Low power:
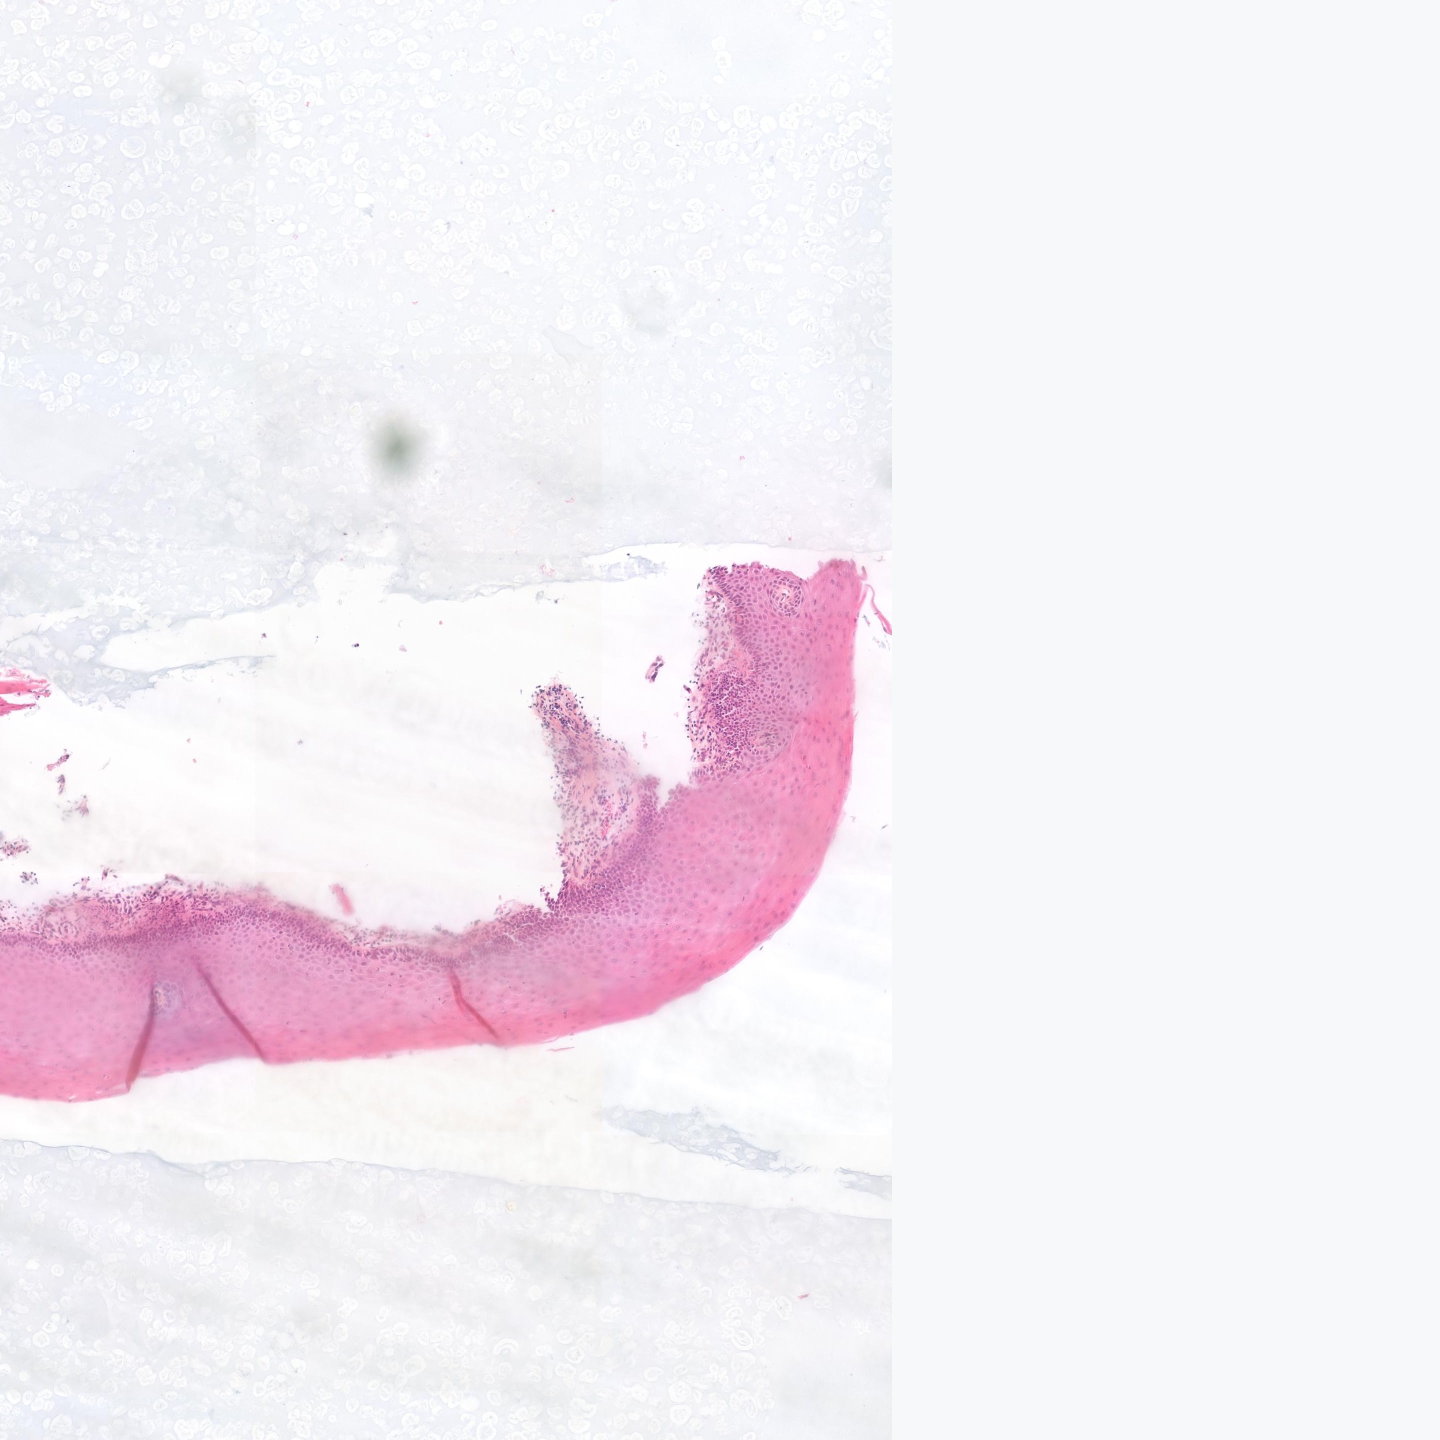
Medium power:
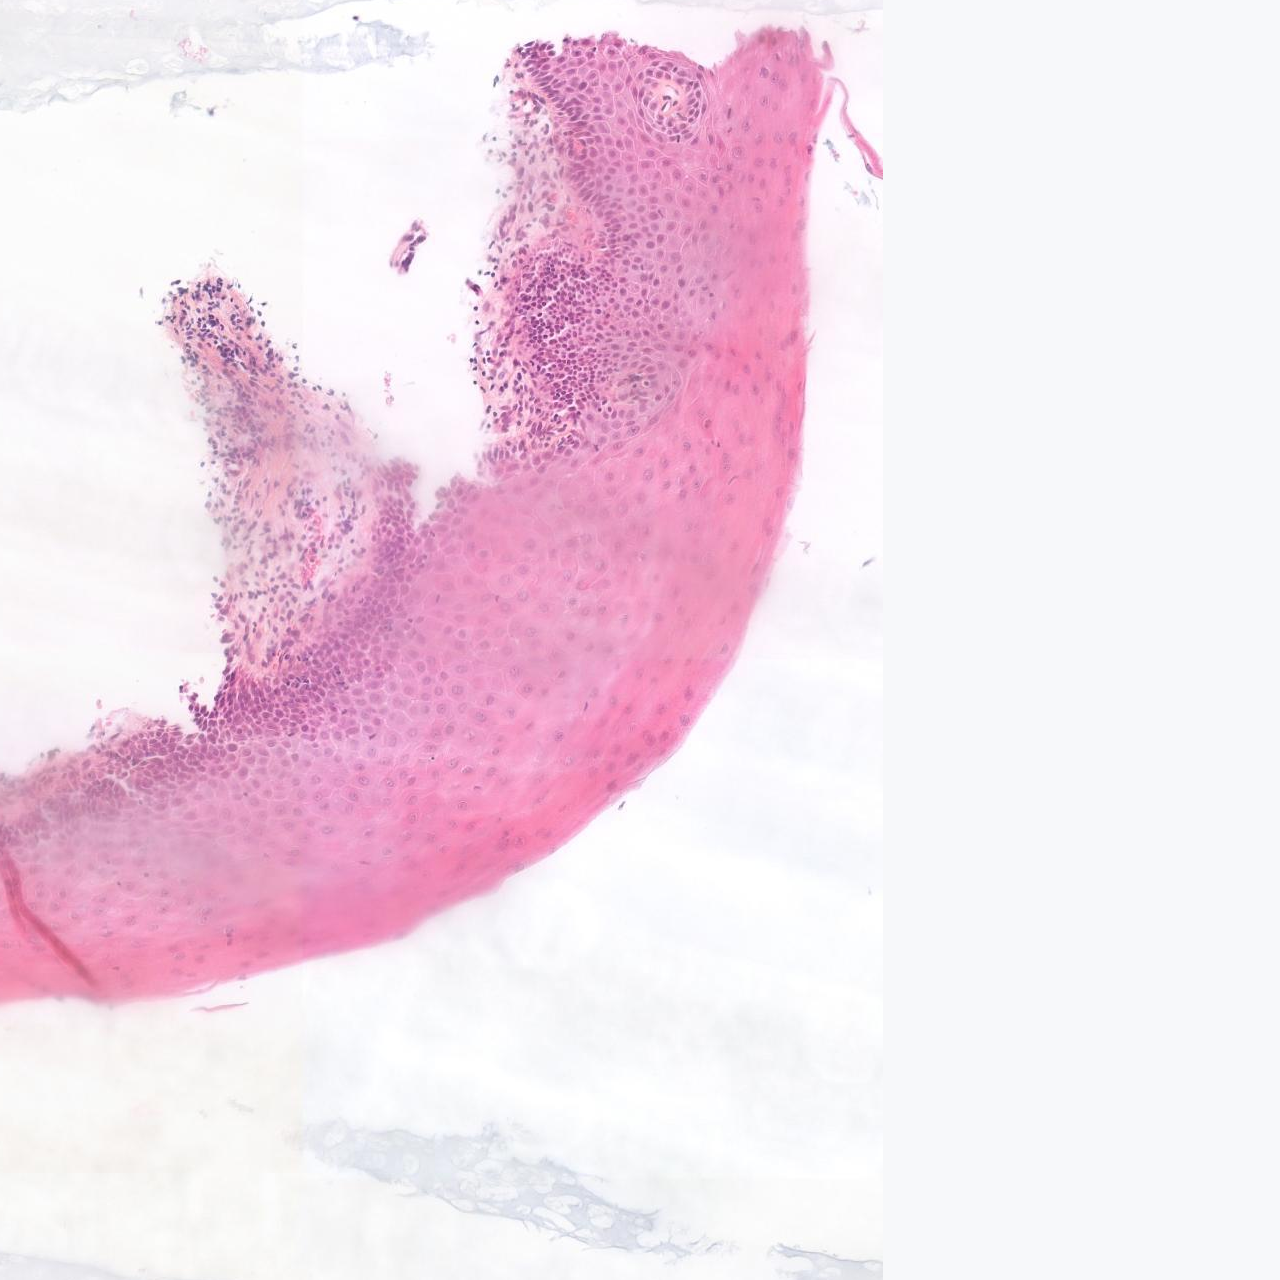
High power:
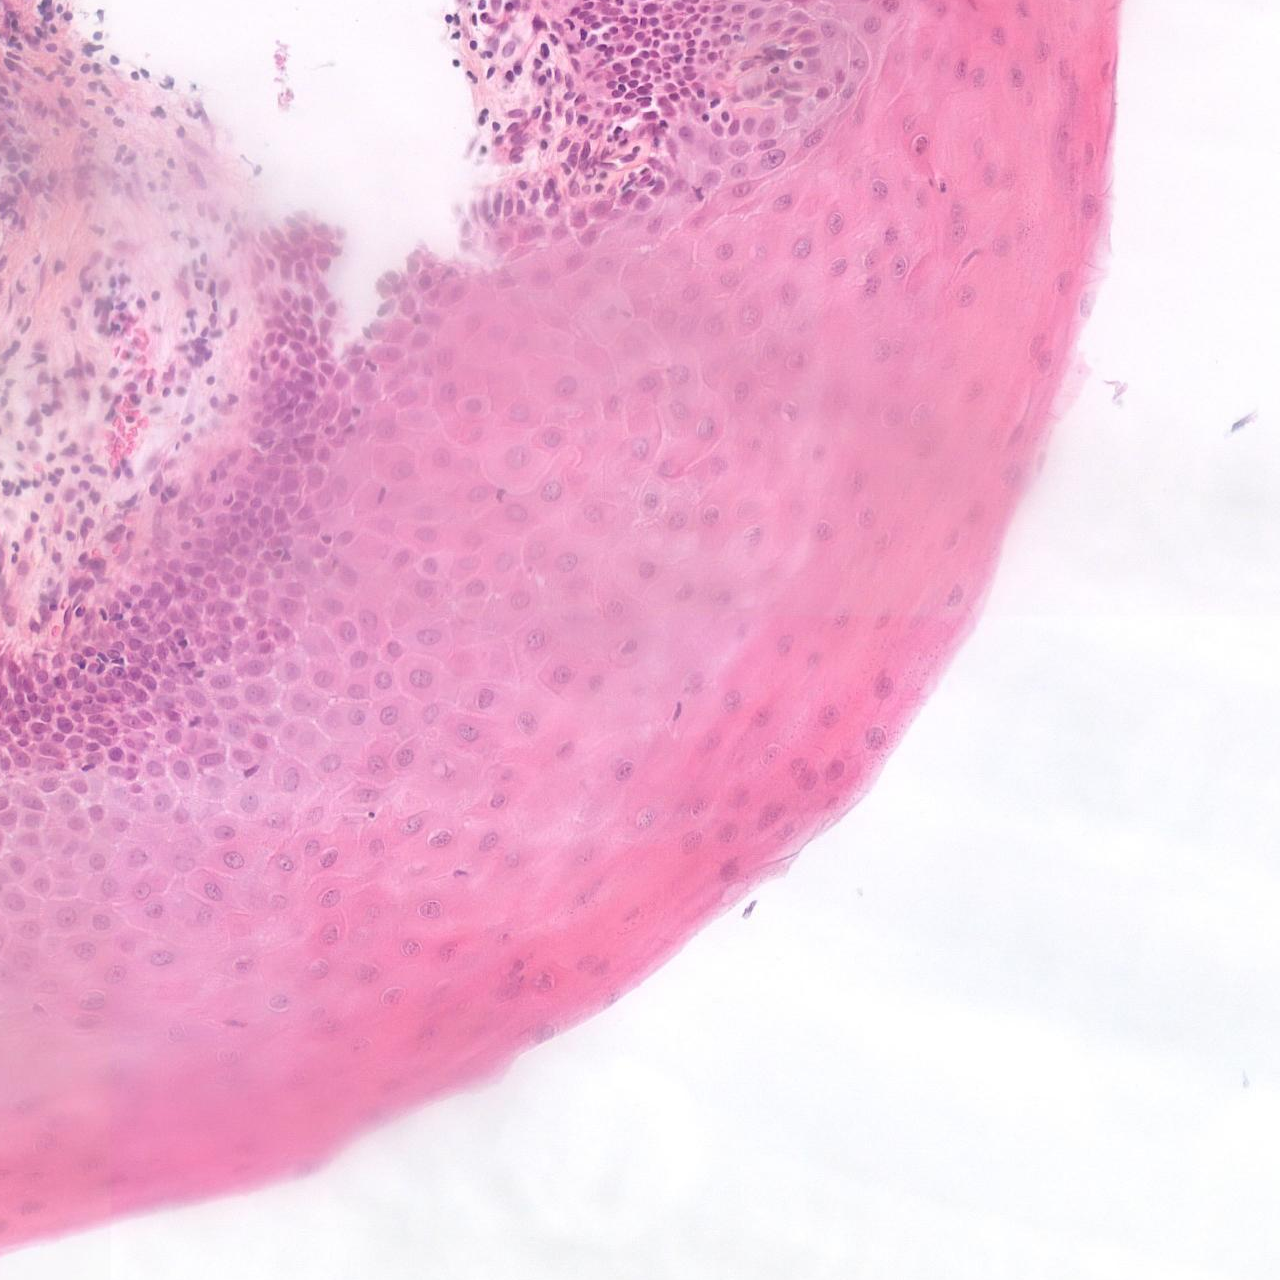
Cervical biopsy.
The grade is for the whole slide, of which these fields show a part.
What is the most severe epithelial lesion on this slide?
Most severe finding on the slide: benign (normal or subnormal).